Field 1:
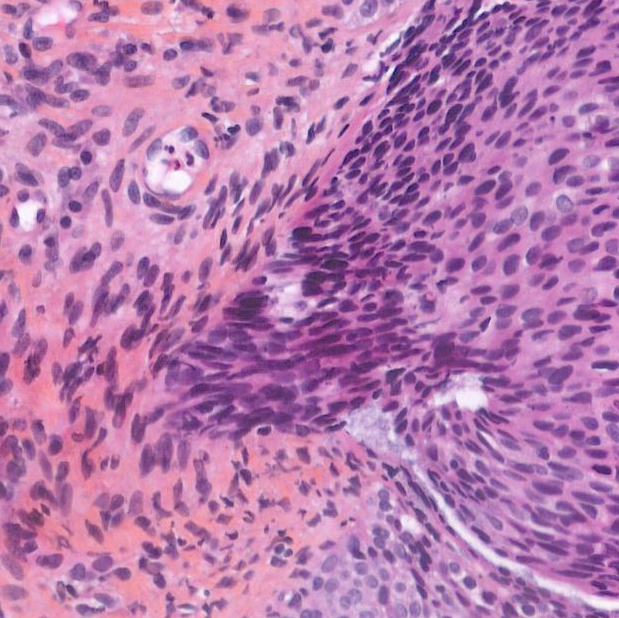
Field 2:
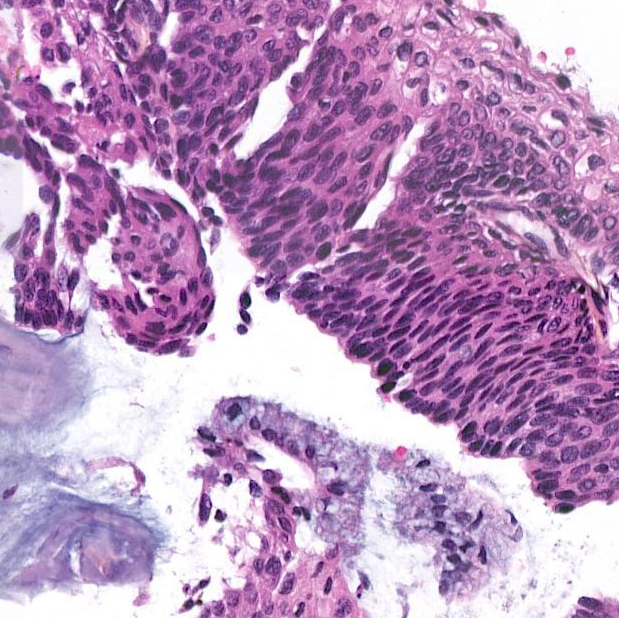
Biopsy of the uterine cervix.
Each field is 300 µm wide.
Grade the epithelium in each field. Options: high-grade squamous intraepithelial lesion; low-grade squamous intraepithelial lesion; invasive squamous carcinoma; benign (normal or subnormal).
Field 1: high-grade squamous intraepithelial lesion.
Field 2: high-grade squamous intraepithelial lesion.